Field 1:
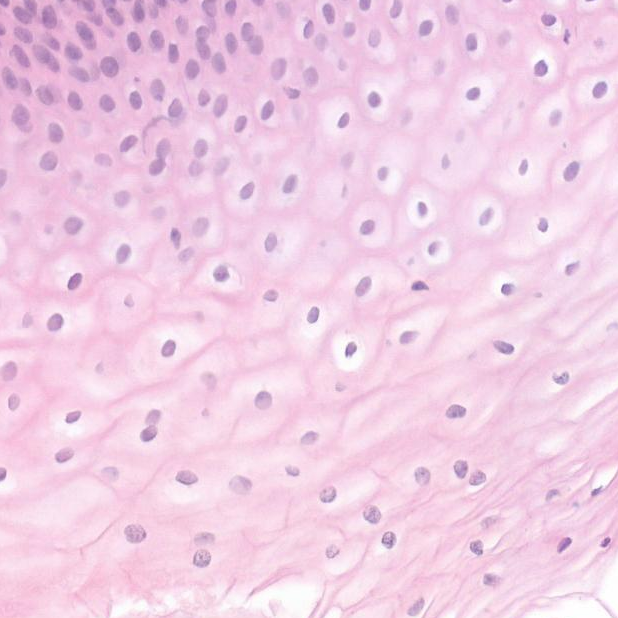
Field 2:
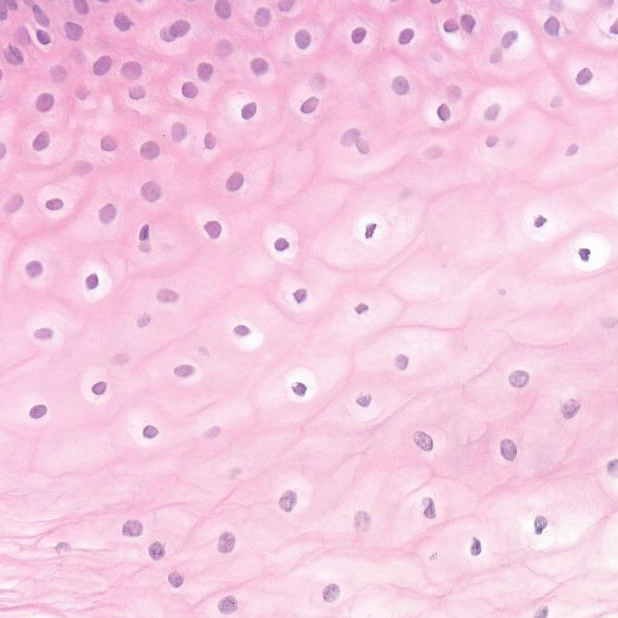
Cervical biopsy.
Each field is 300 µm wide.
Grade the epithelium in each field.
Field 1: benign (normal or subnormal).
Field 2: benign (normal or subnormal).